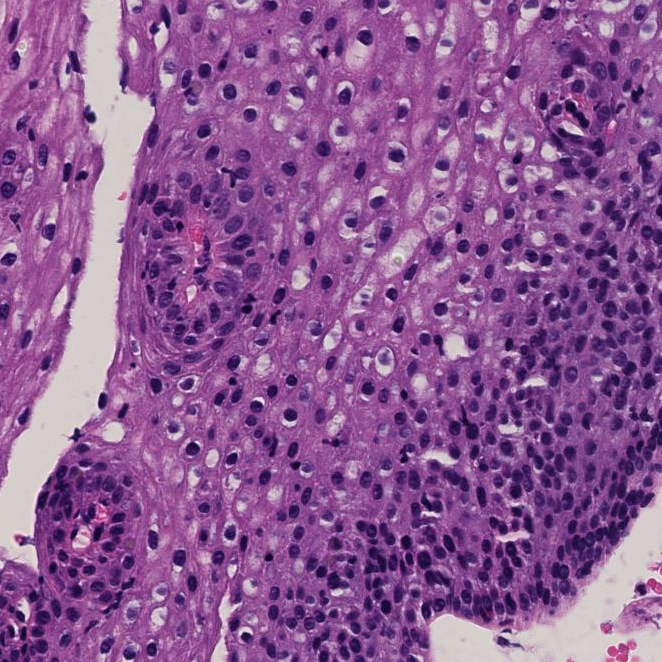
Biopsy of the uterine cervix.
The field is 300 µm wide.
Low-grade squamous intraepithelial lesion.